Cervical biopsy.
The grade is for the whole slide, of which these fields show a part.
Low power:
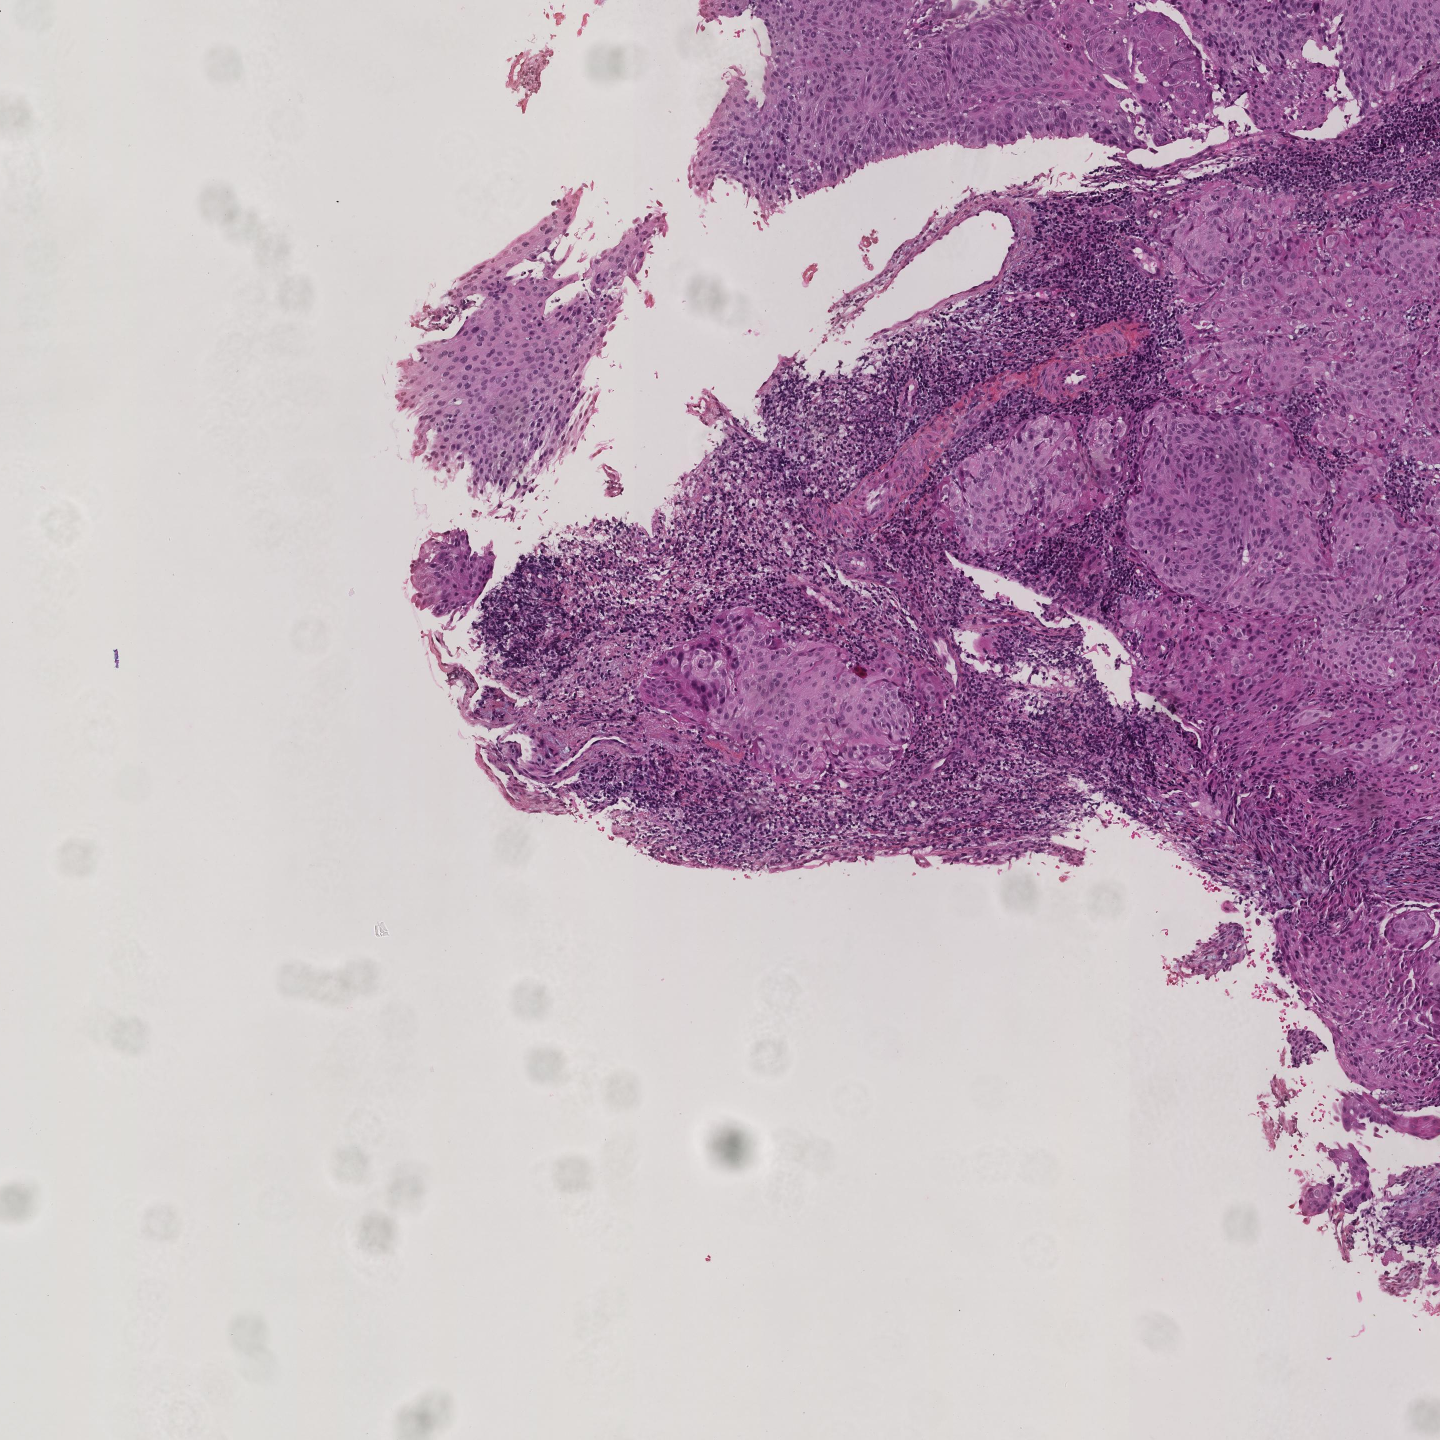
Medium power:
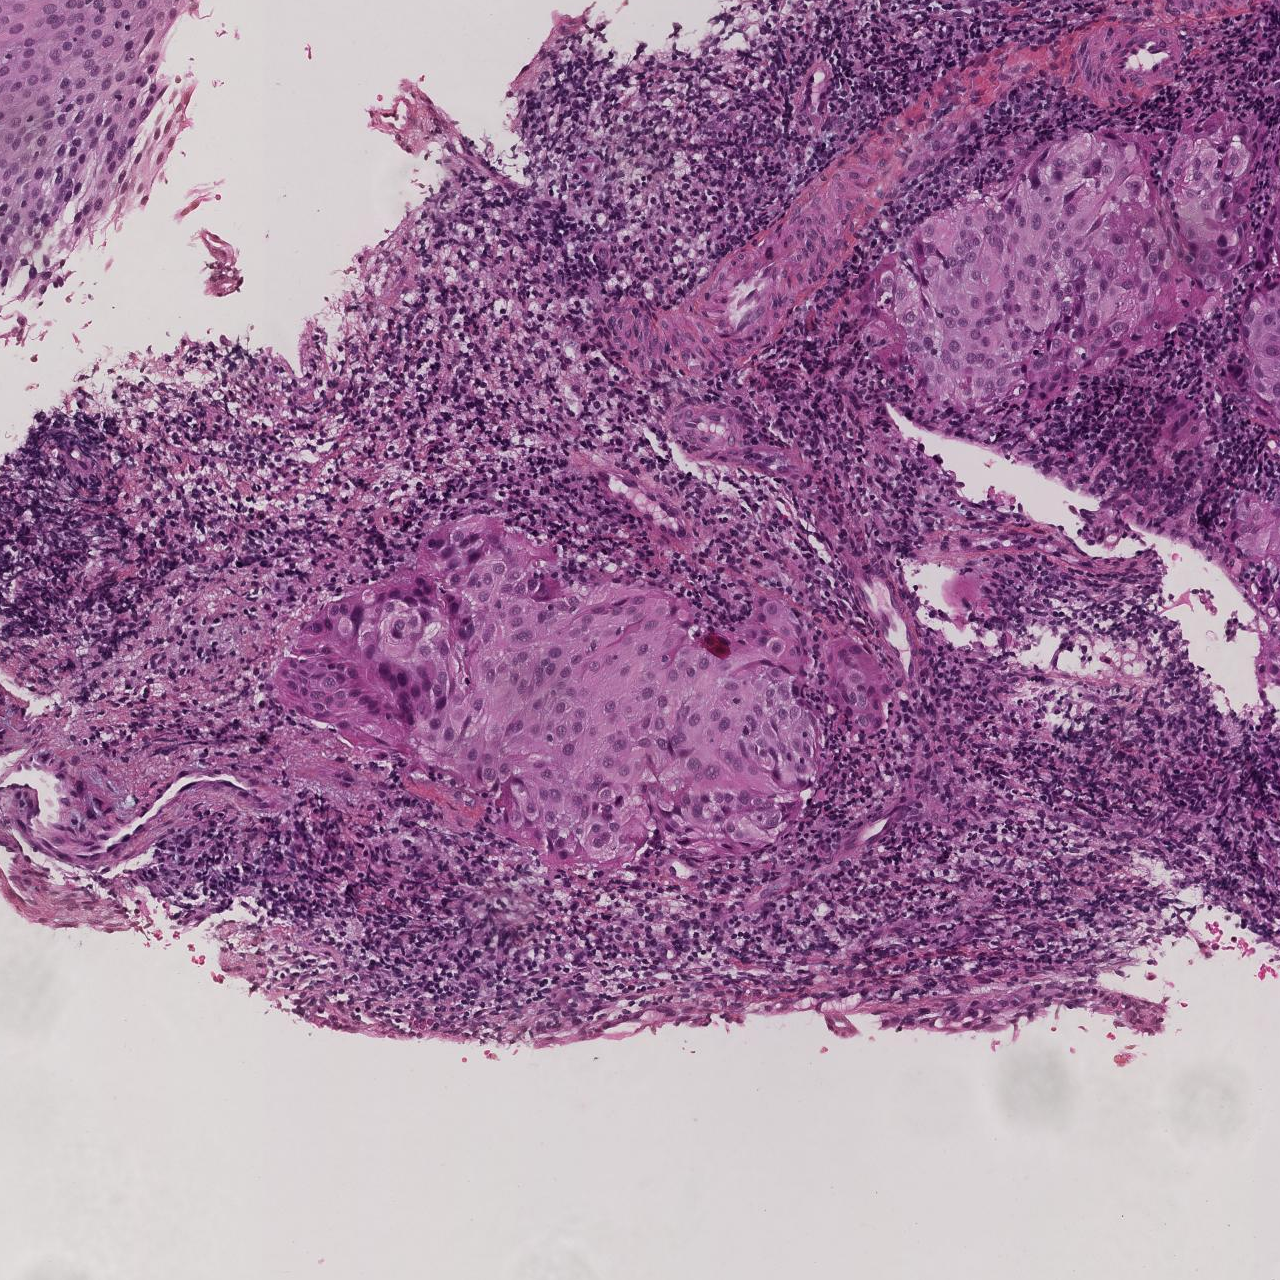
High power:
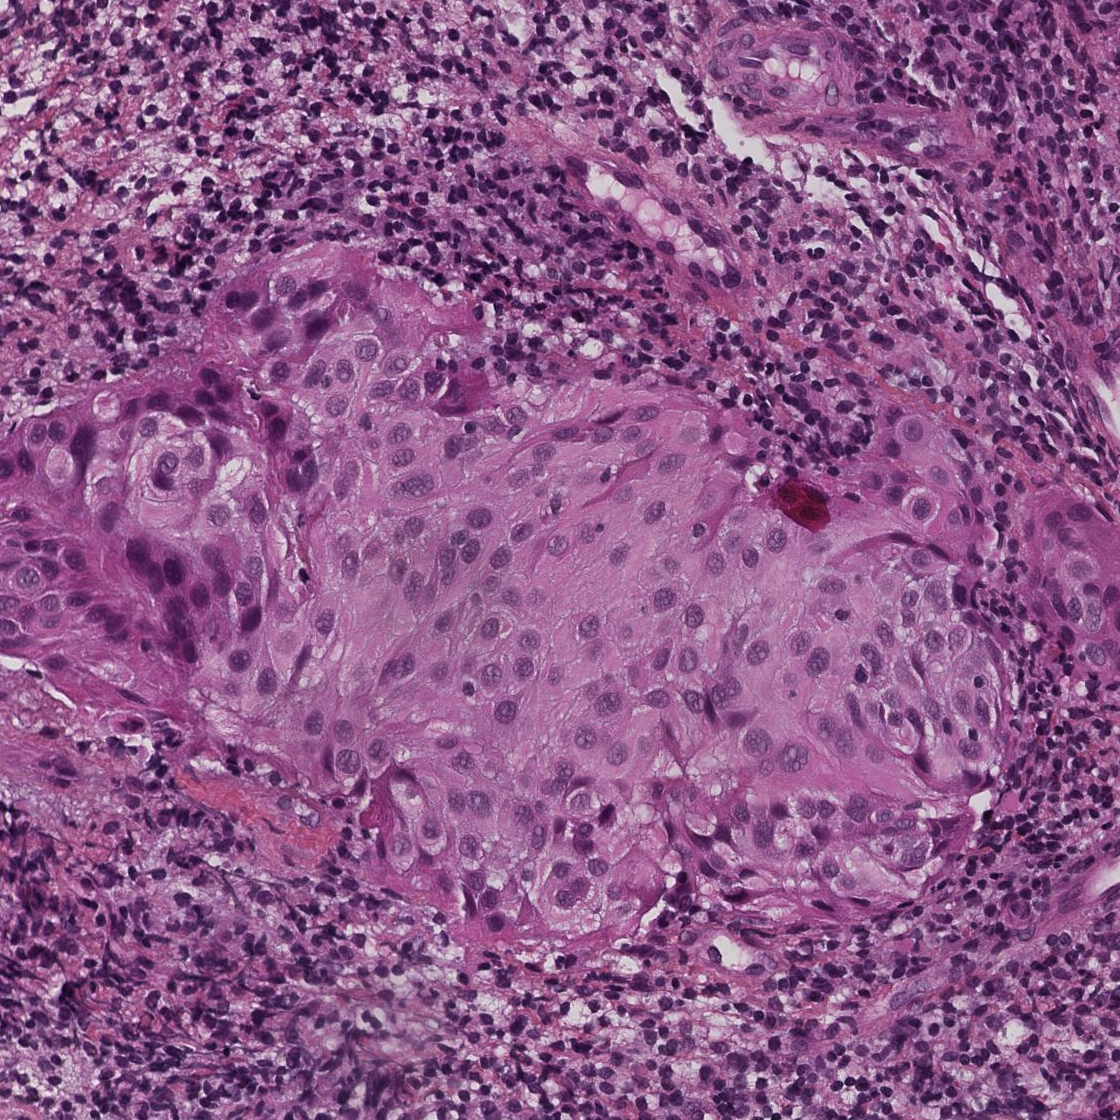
Slide grade: invasive cancer (squamous carcinoma).